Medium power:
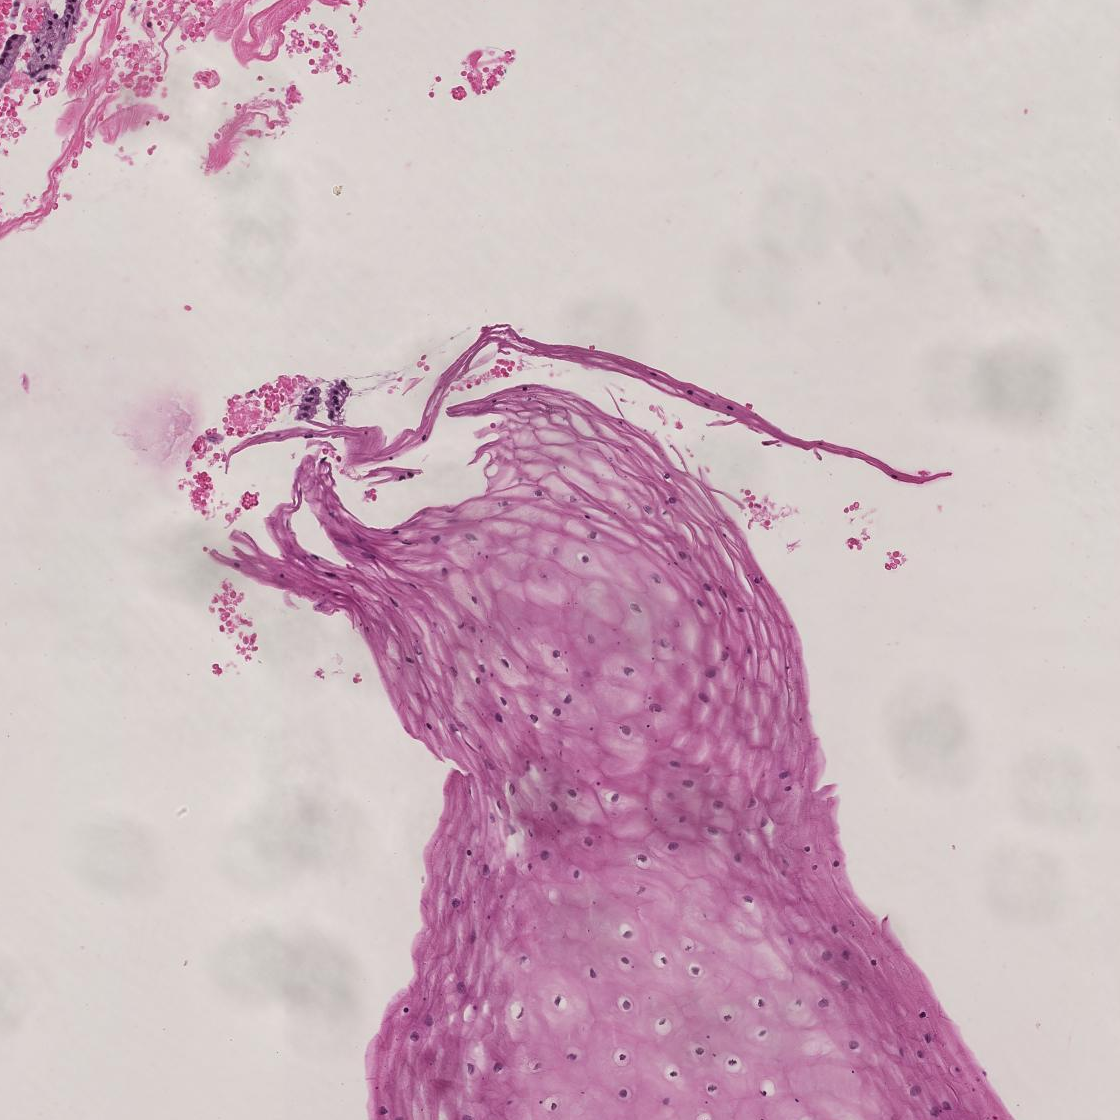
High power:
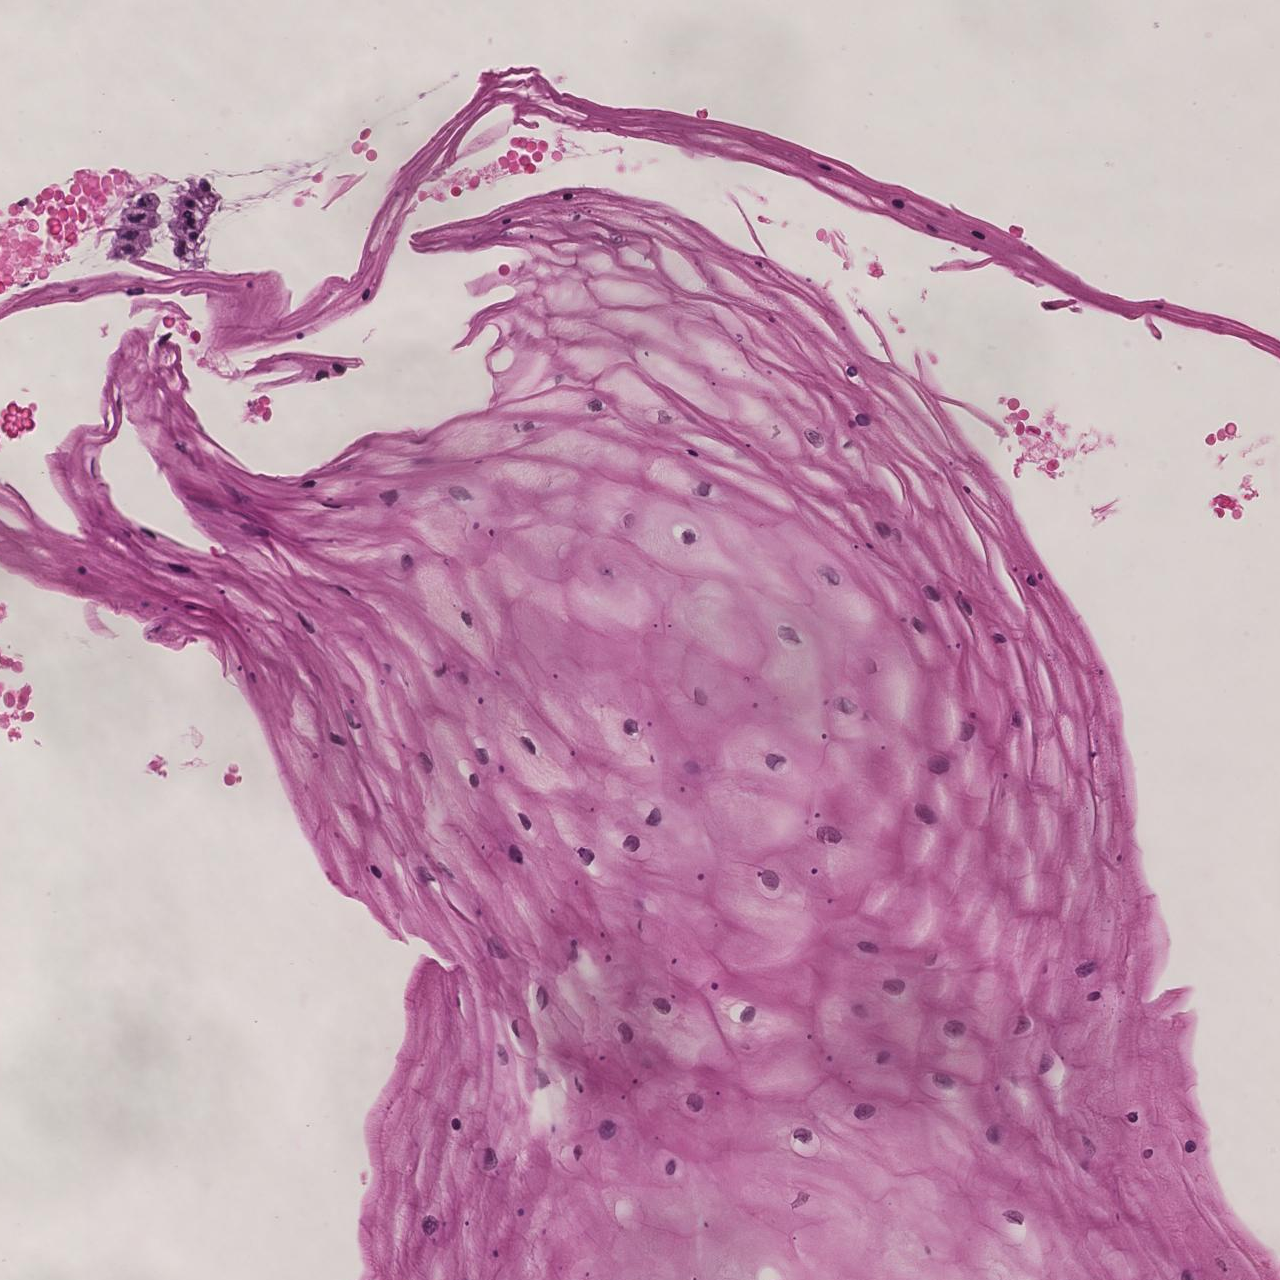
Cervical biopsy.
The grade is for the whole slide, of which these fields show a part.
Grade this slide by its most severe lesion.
Slide grade: benign (normal or subnormal).